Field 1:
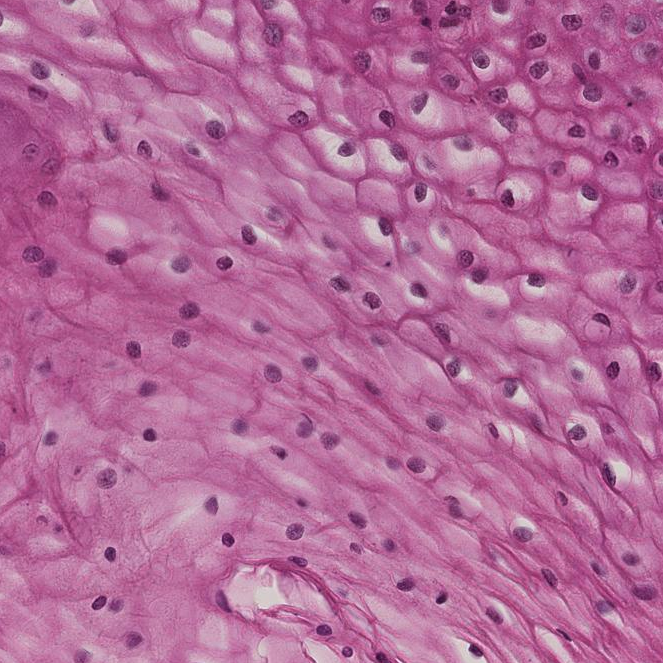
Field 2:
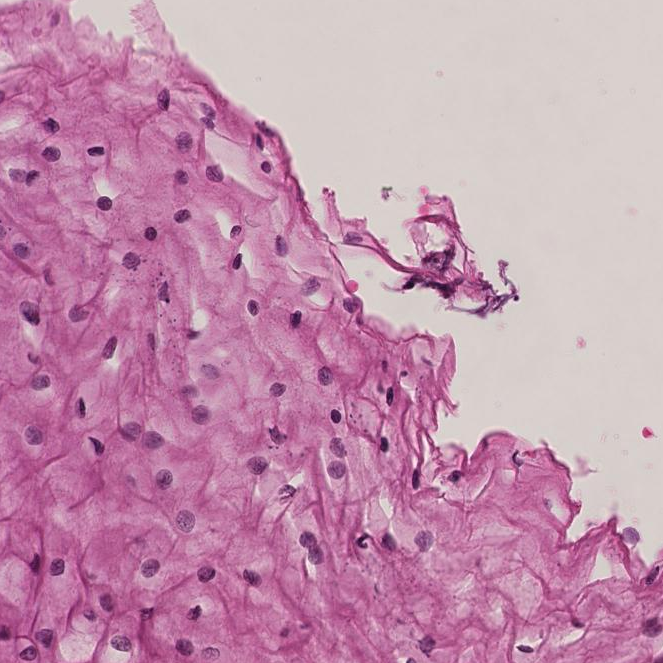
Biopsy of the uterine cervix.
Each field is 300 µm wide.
Field 1: benign (normal or subnormal).
Field 2: benign (normal or subnormal).